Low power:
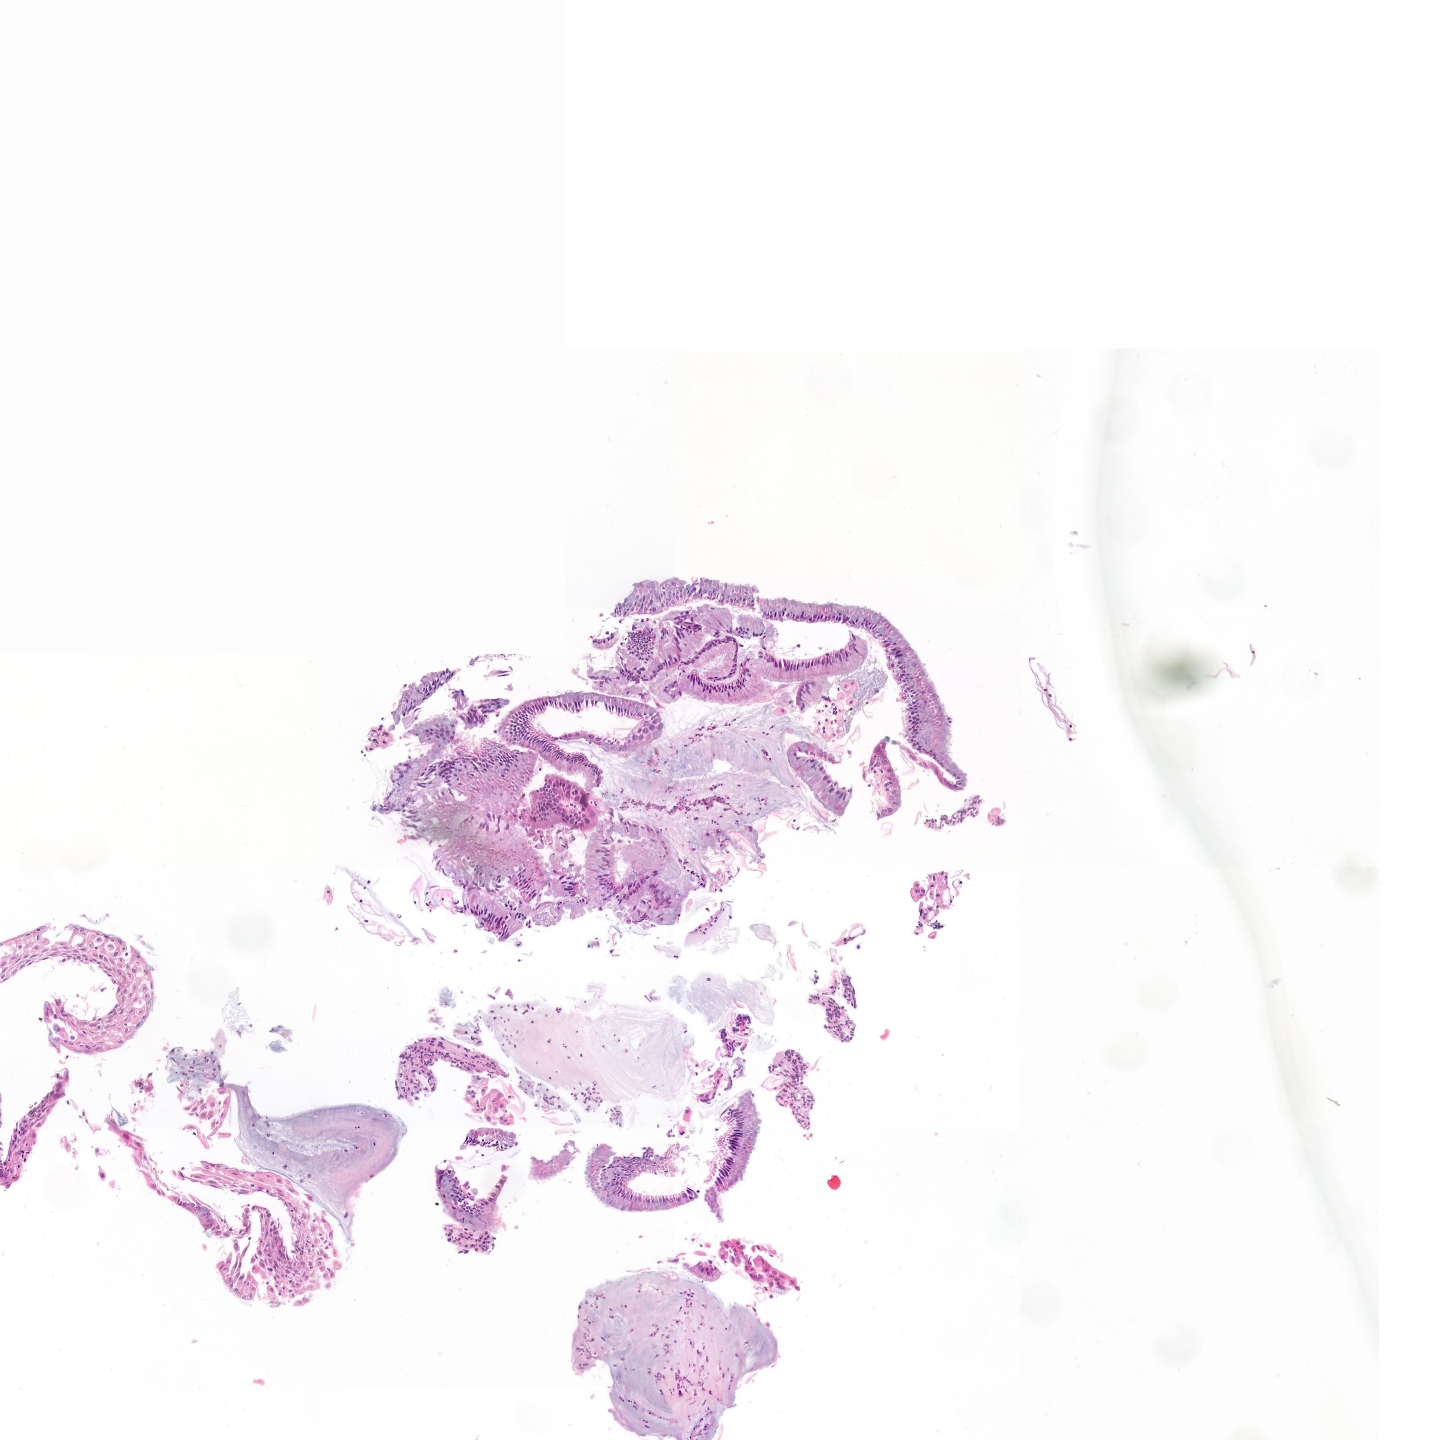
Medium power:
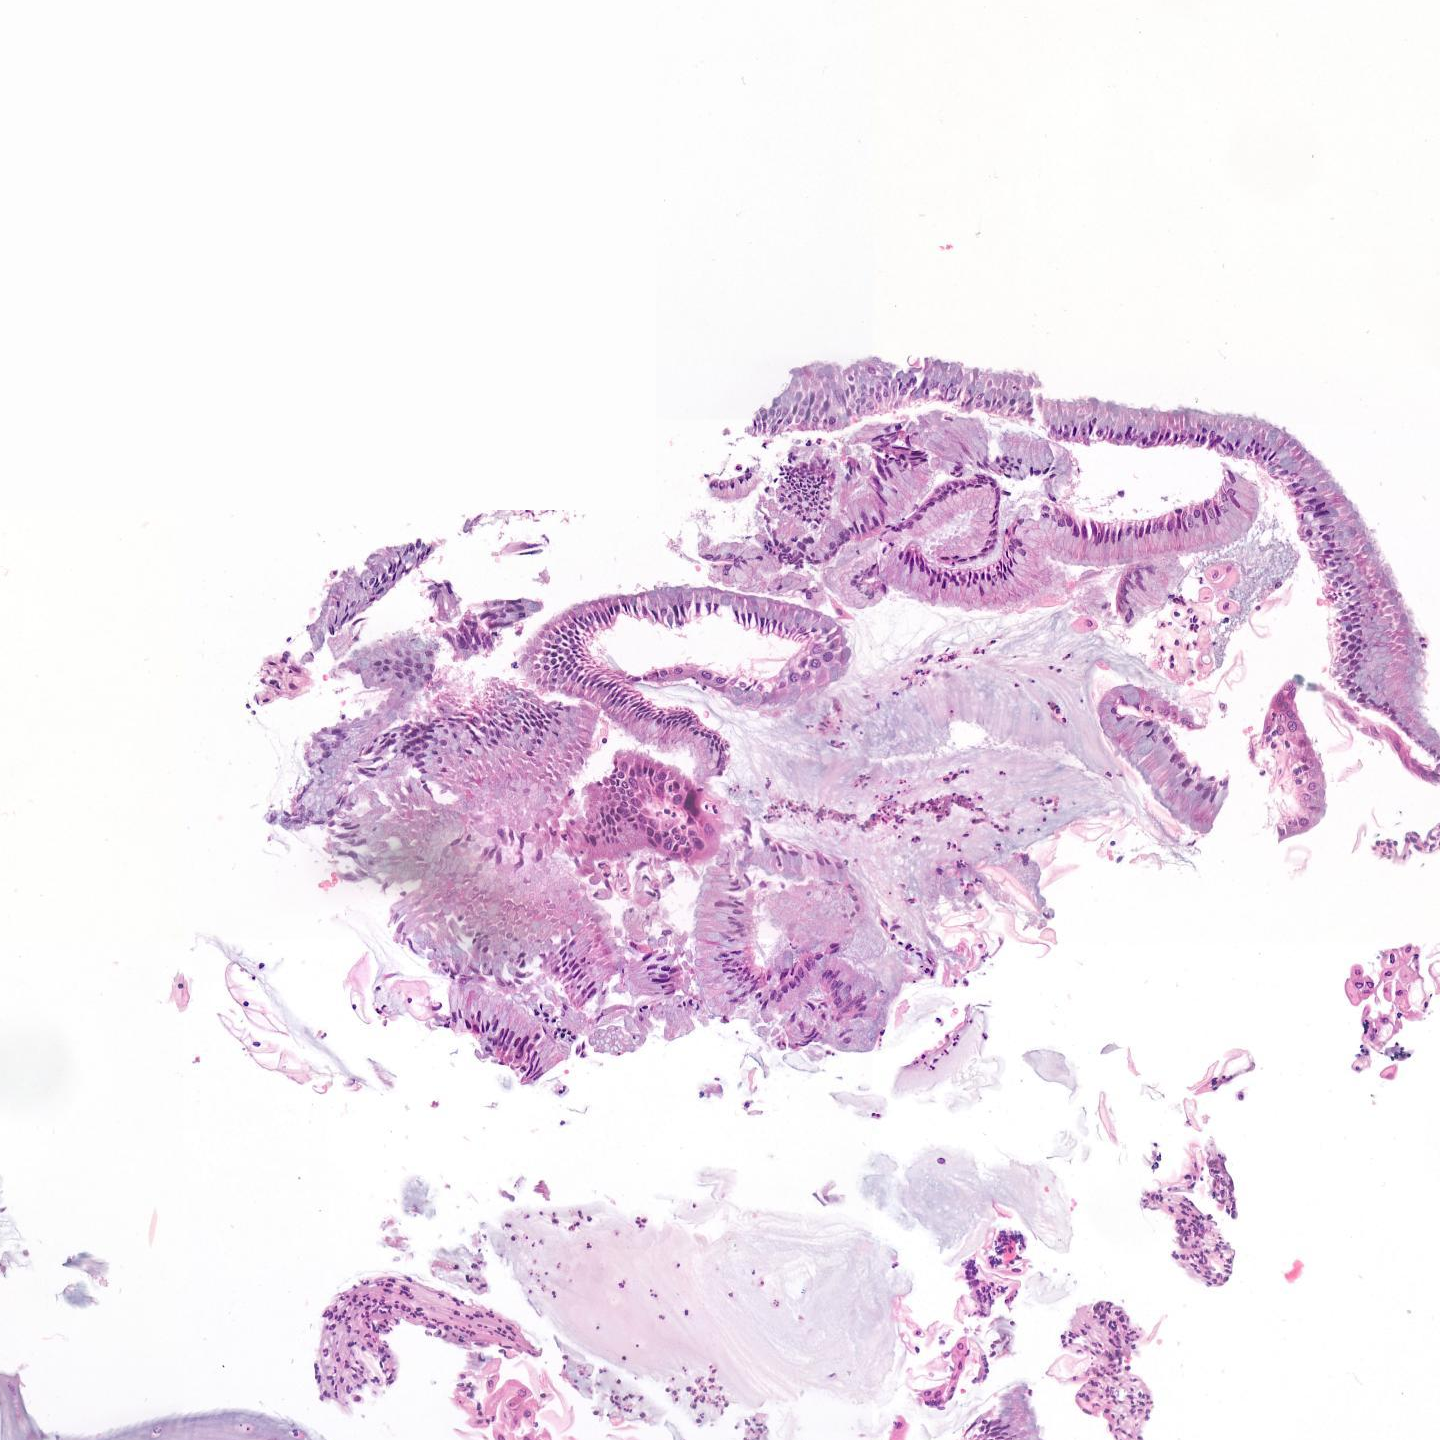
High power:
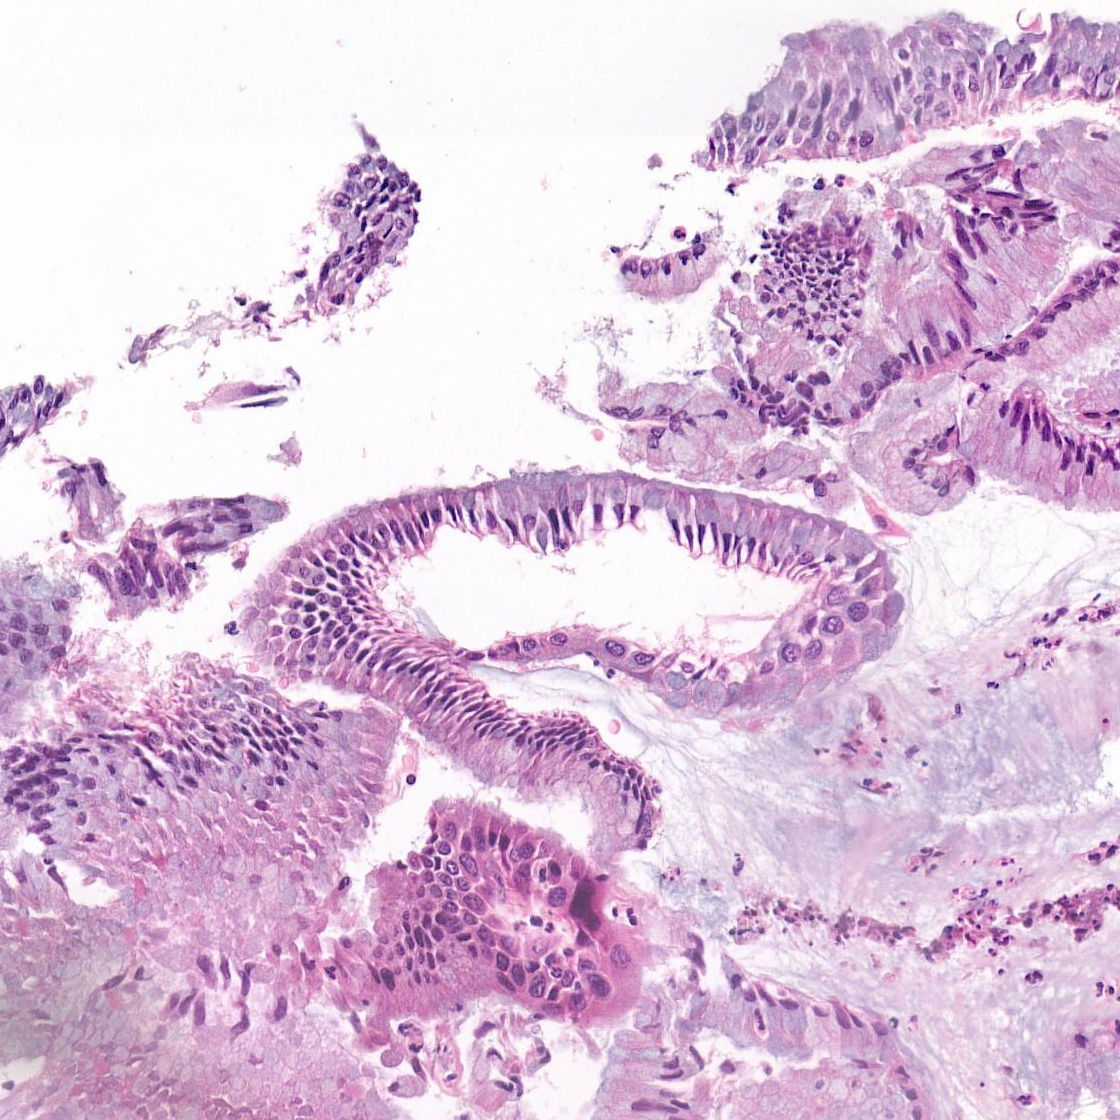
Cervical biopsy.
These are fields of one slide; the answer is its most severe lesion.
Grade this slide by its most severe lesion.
Slide grade: benign.